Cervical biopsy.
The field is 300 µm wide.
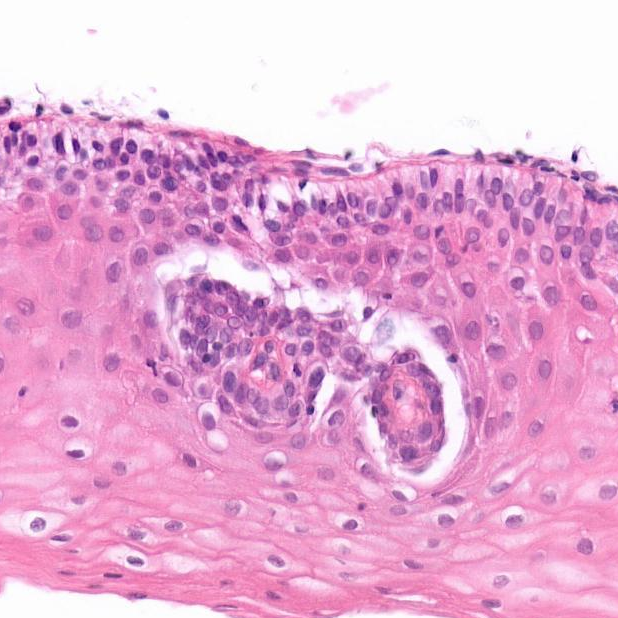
Benign.